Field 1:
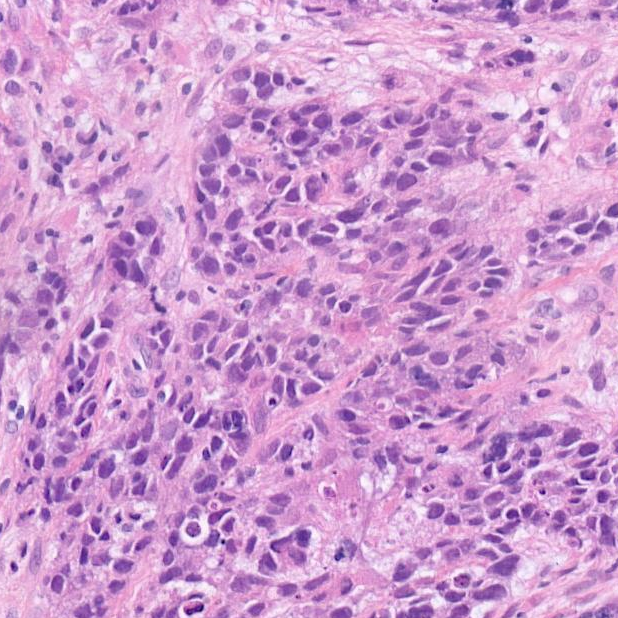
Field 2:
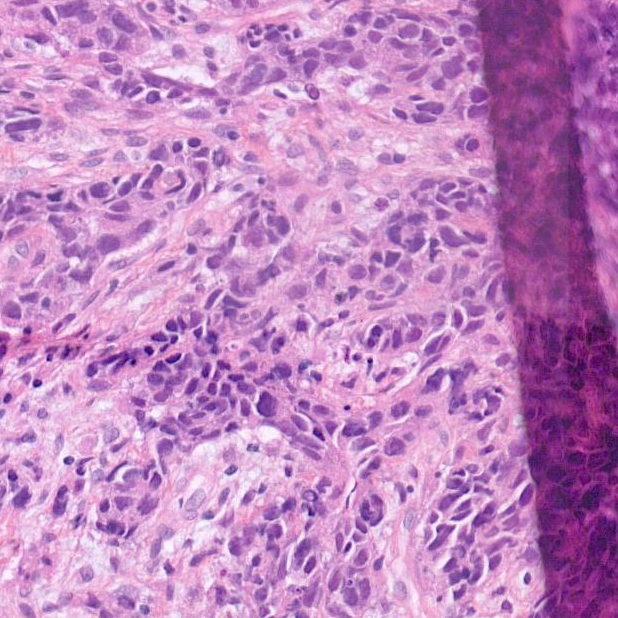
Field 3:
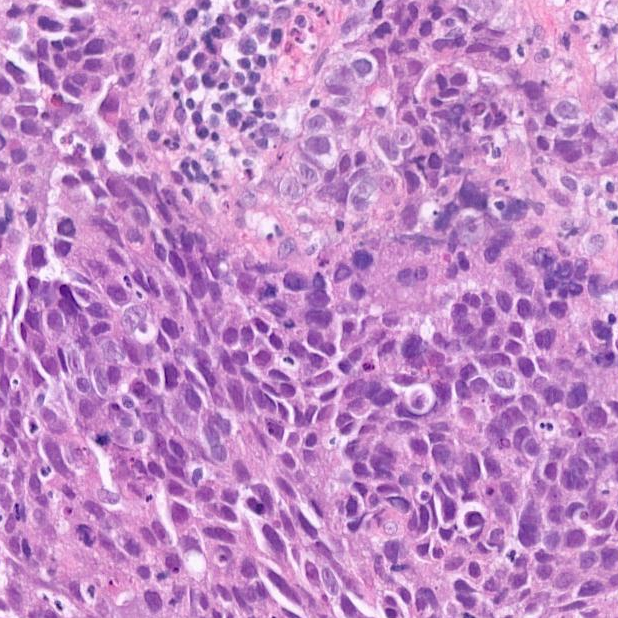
Biopsy of the uterine cervix.
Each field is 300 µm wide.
Field 1: invasive squamous carcinoma.
Field 2: invasive squamous carcinoma.
Field 3: invasive squamous carcinoma.